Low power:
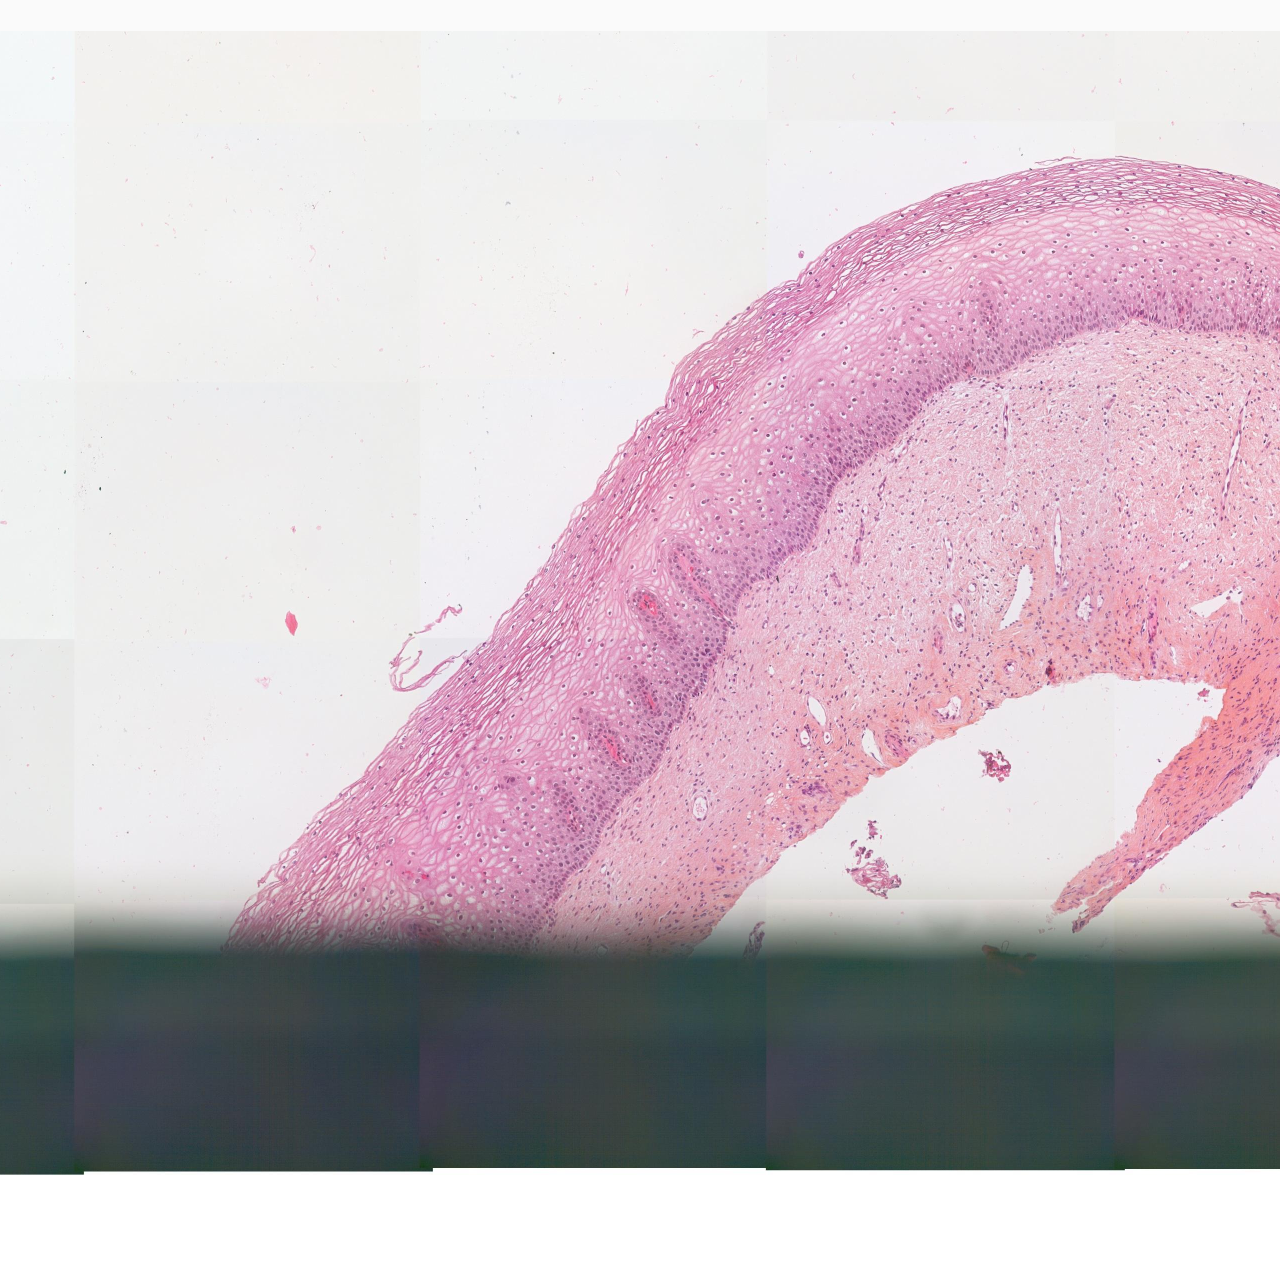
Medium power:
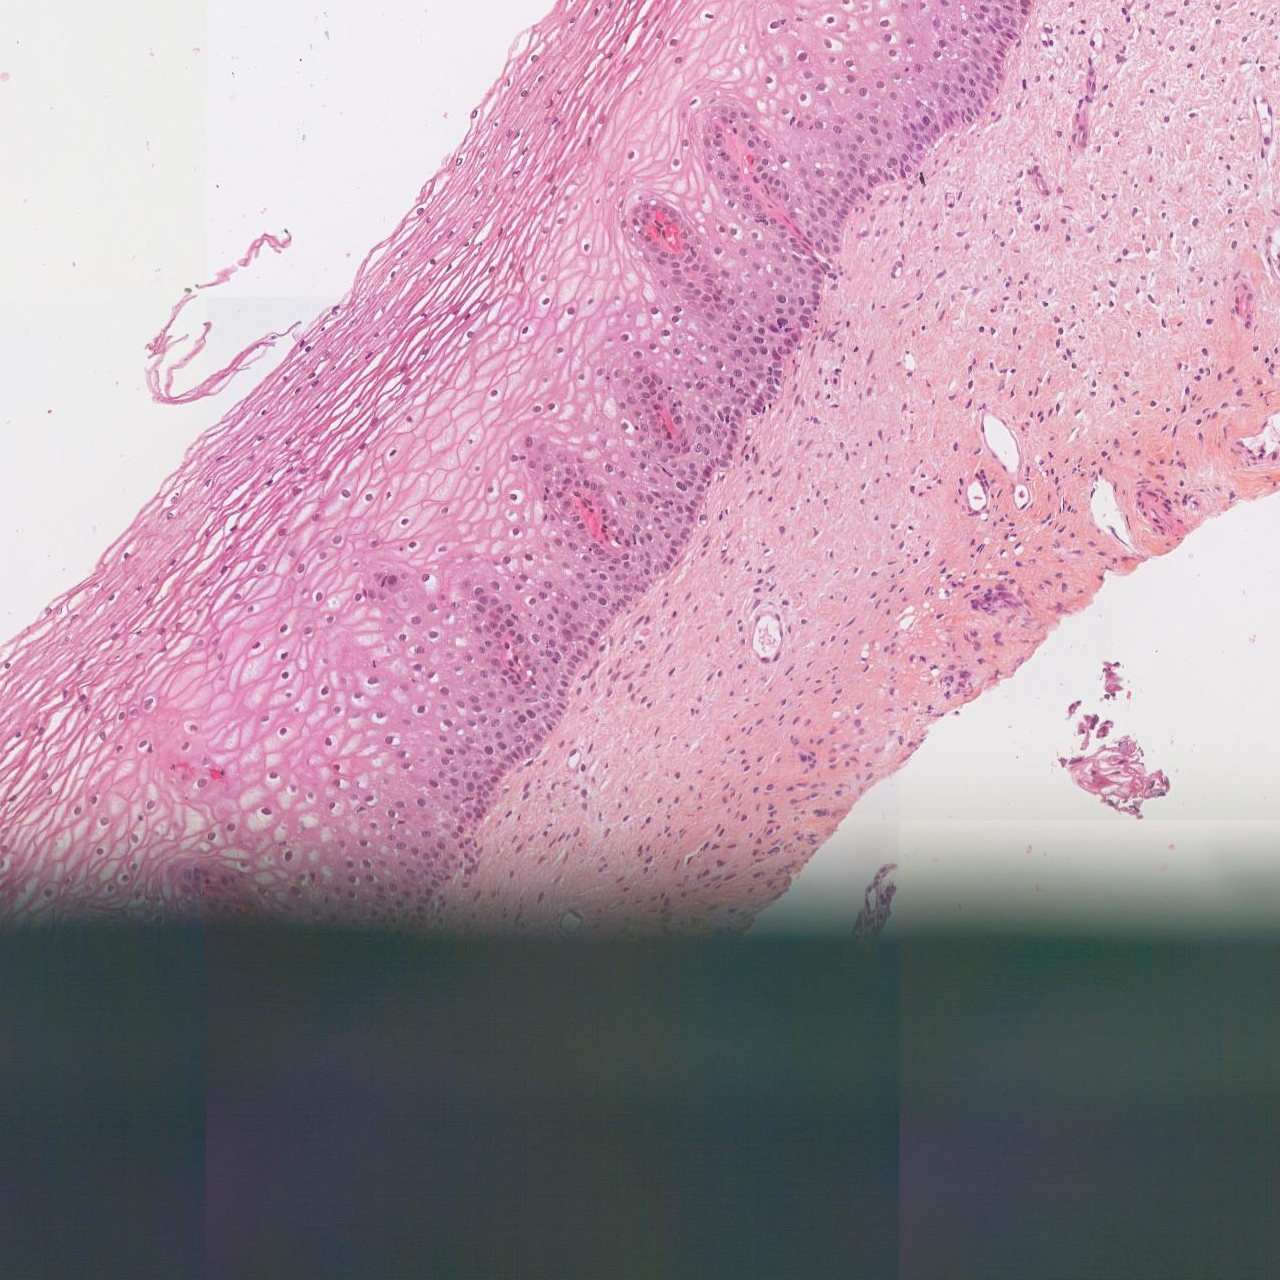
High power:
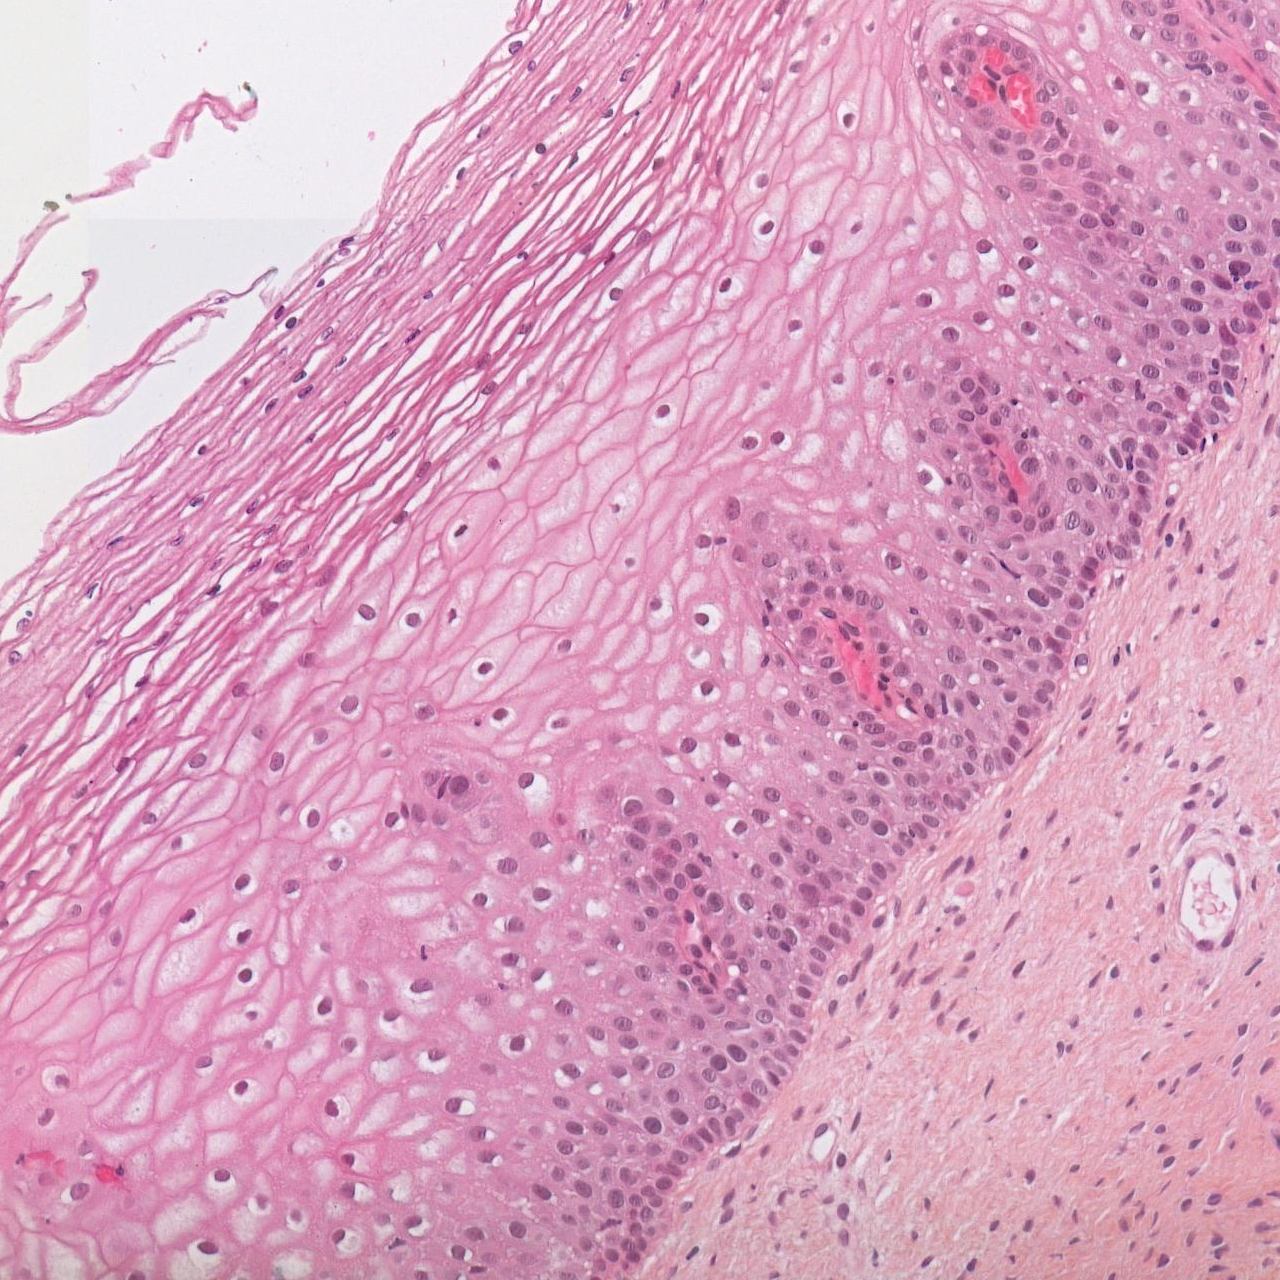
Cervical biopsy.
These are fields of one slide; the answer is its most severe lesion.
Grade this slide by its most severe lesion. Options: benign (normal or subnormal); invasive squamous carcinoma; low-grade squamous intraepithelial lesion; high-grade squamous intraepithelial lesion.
Benign (normal or subnormal).